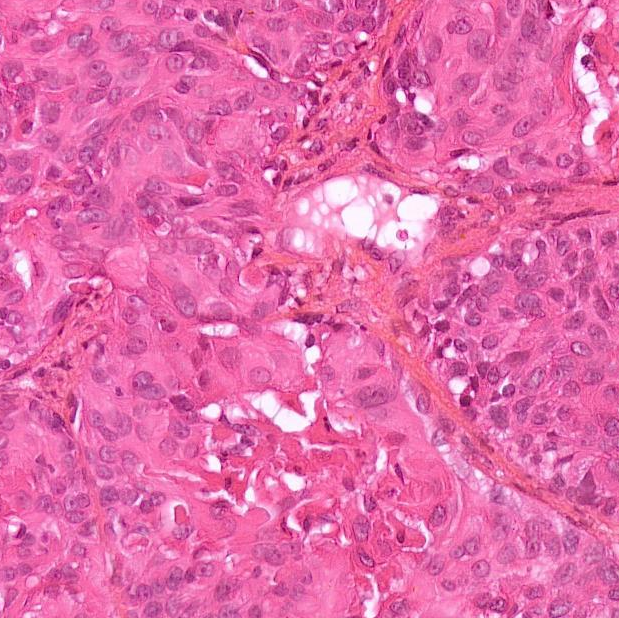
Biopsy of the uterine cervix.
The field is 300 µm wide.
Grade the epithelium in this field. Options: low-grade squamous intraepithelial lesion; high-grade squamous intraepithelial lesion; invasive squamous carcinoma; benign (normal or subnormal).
Invasive squamous carcinoma.